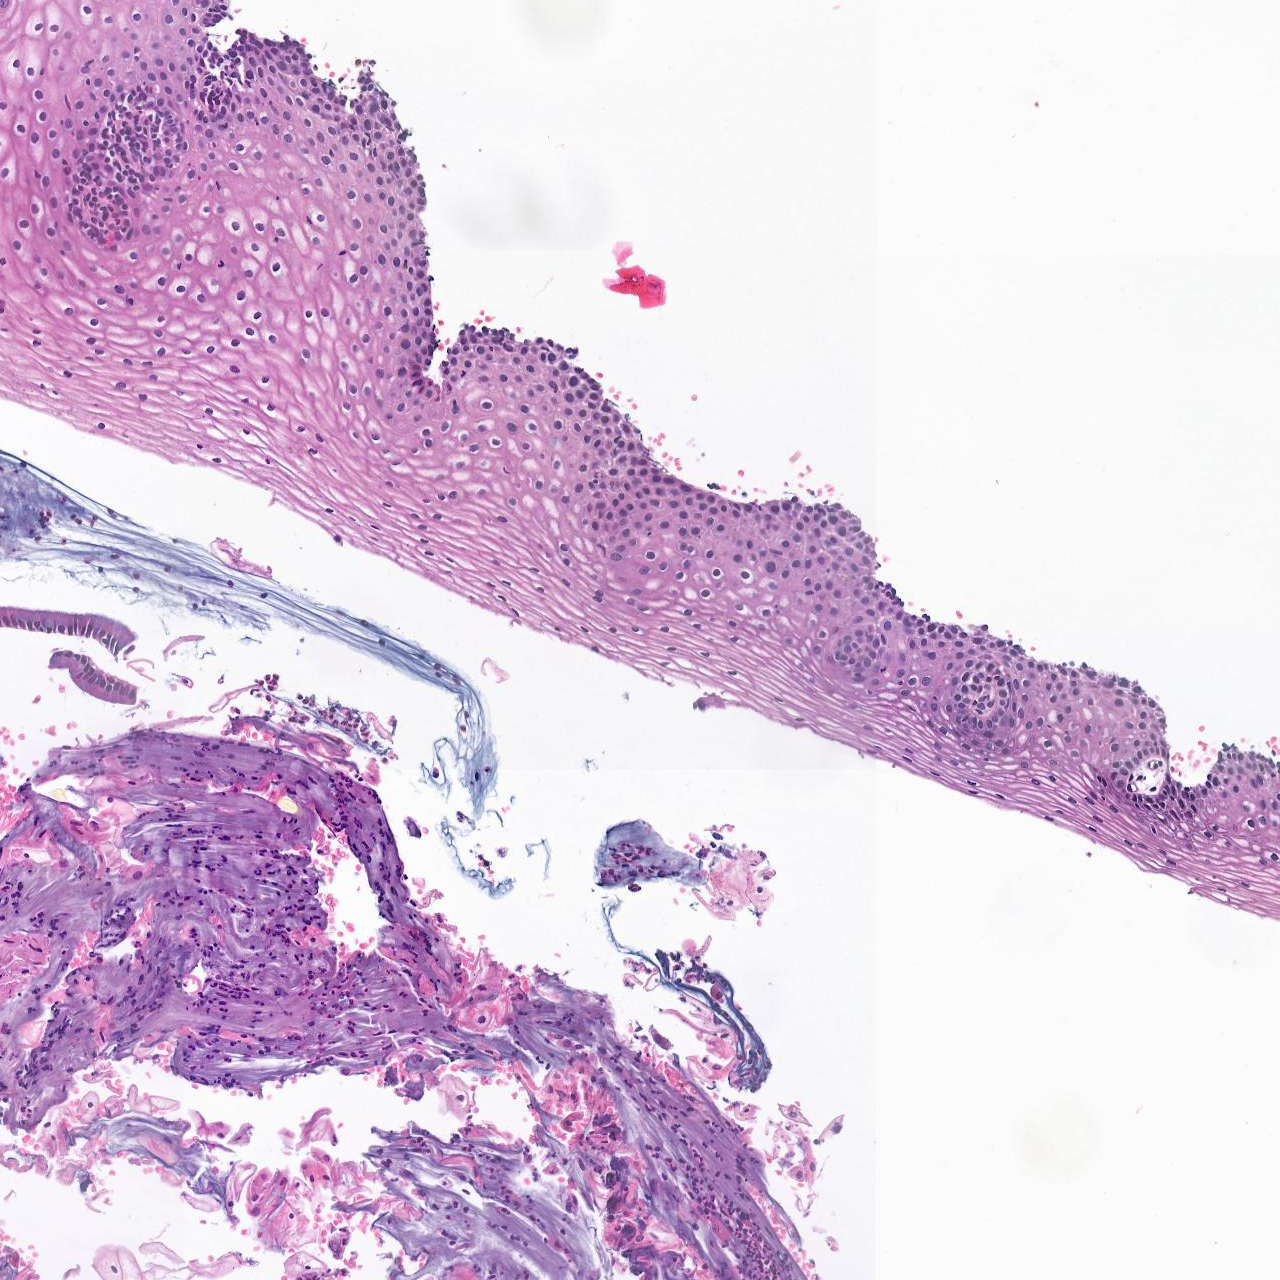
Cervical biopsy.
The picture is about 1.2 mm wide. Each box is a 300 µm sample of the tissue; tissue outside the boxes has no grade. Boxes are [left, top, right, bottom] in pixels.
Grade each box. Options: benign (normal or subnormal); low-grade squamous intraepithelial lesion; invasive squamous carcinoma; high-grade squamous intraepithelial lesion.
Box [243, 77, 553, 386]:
Benign (normal or subnormal).
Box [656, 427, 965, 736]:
Benign (normal or subnormal).